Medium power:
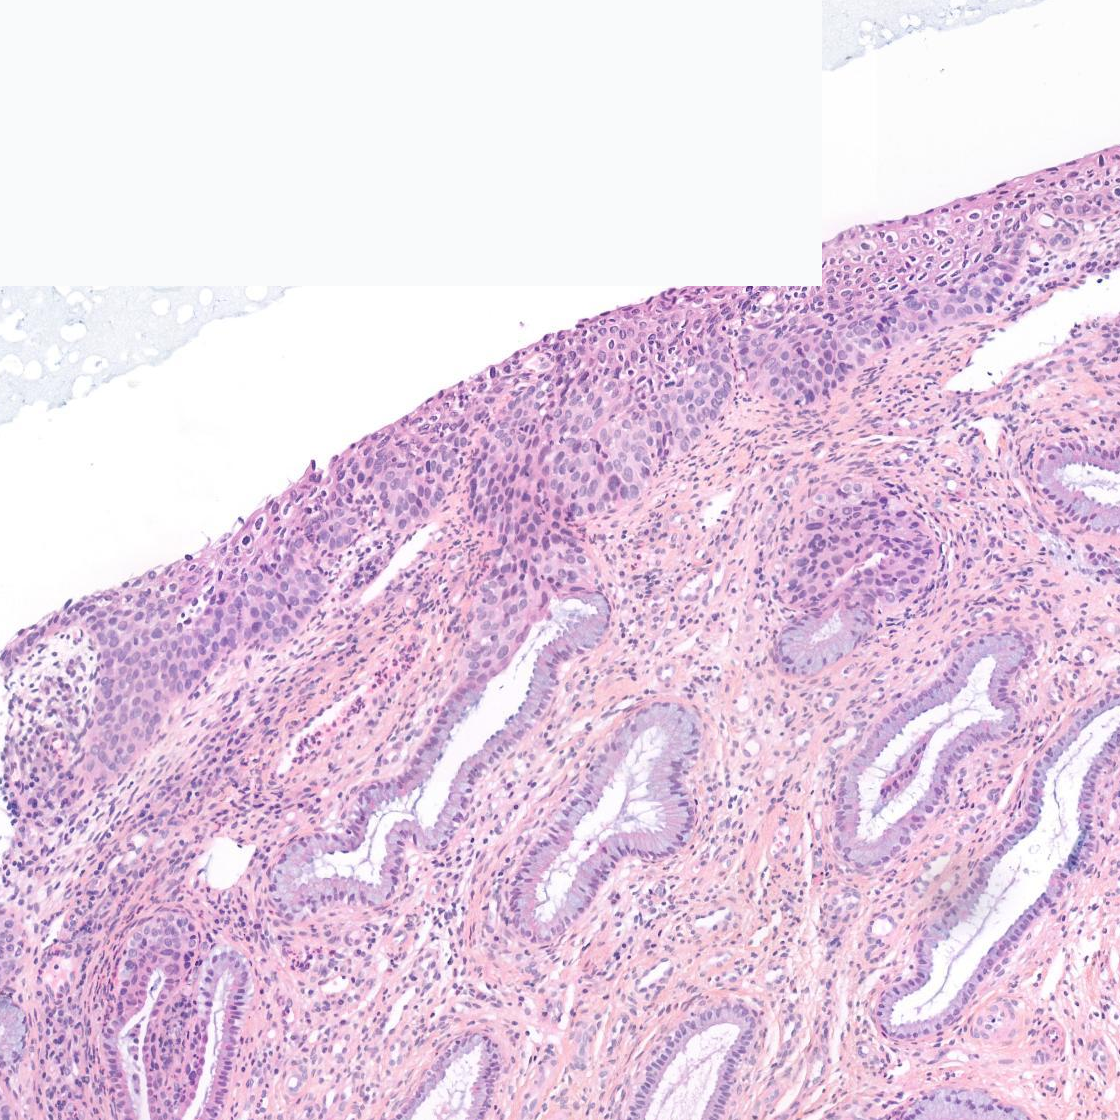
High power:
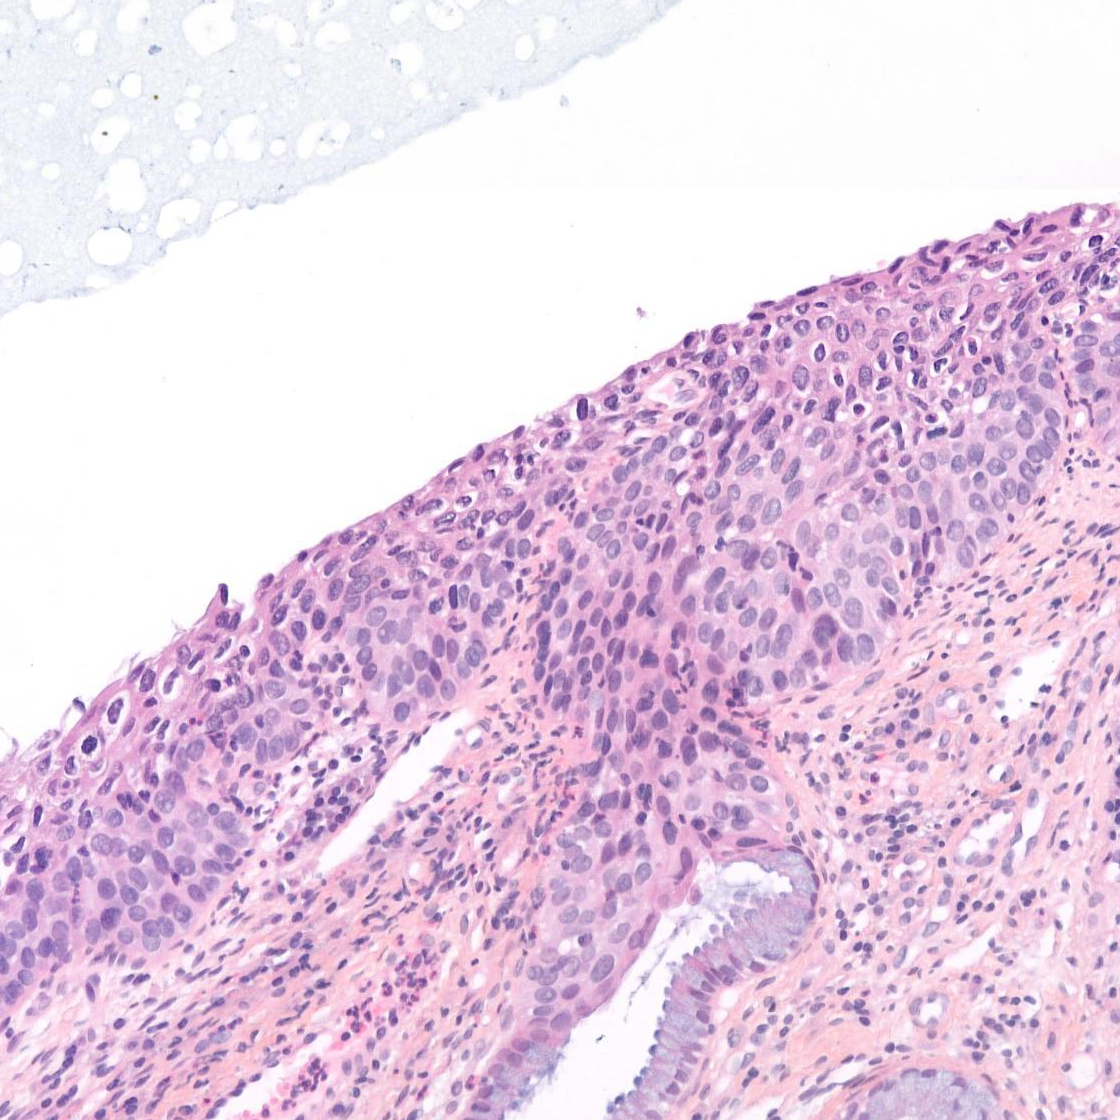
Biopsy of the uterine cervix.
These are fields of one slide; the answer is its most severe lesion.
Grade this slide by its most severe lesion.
Most severe finding on the slide: HSIL (high-grade squamous intraepithelial lesion).